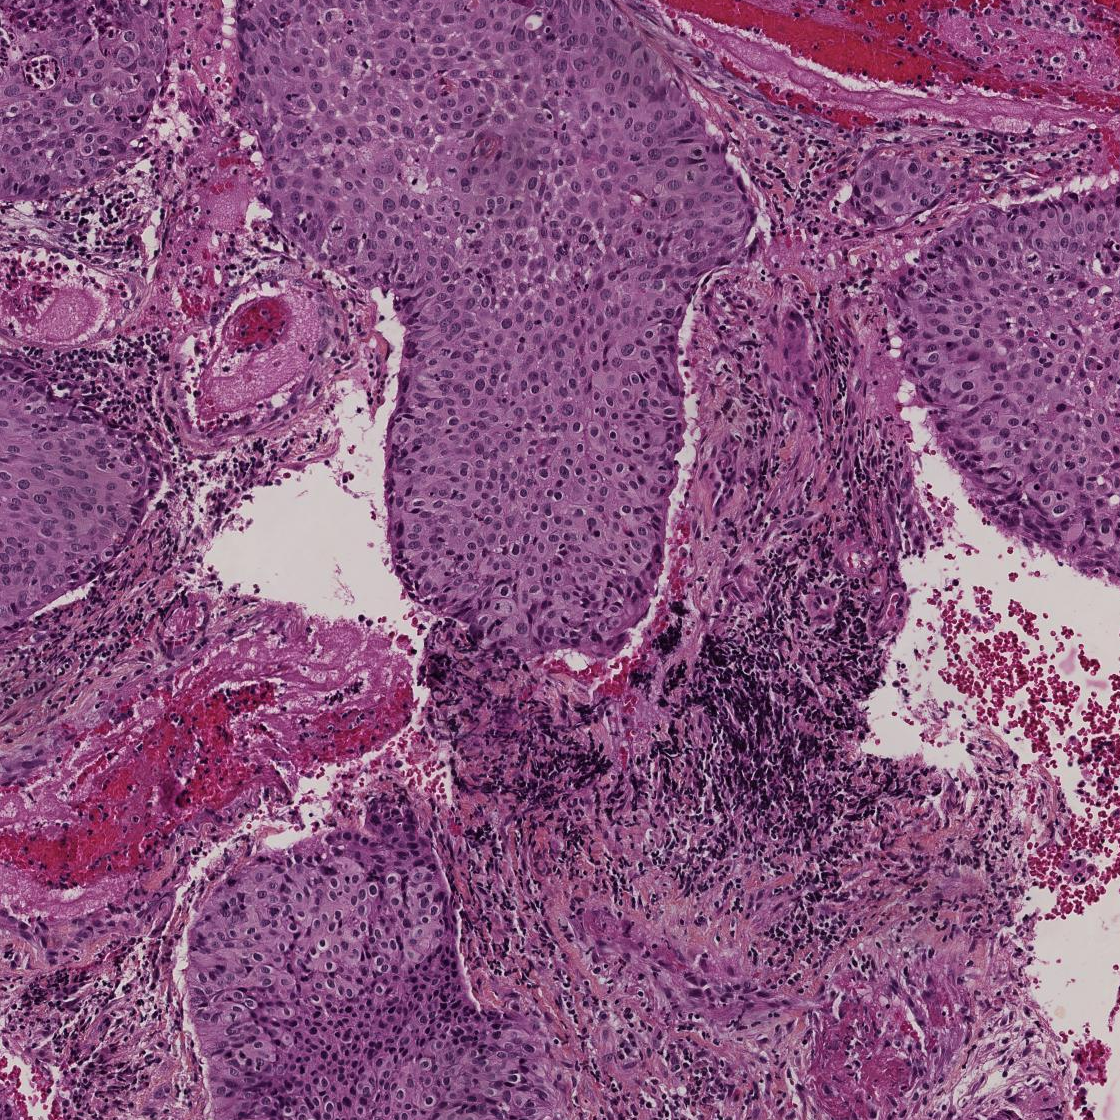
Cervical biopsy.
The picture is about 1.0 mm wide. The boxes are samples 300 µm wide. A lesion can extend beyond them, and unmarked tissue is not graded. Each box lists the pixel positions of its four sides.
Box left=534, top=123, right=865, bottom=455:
Invasive cancer (squamous carcinoma).
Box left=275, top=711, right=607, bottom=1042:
Invasive cancer (squamous carcinoma).